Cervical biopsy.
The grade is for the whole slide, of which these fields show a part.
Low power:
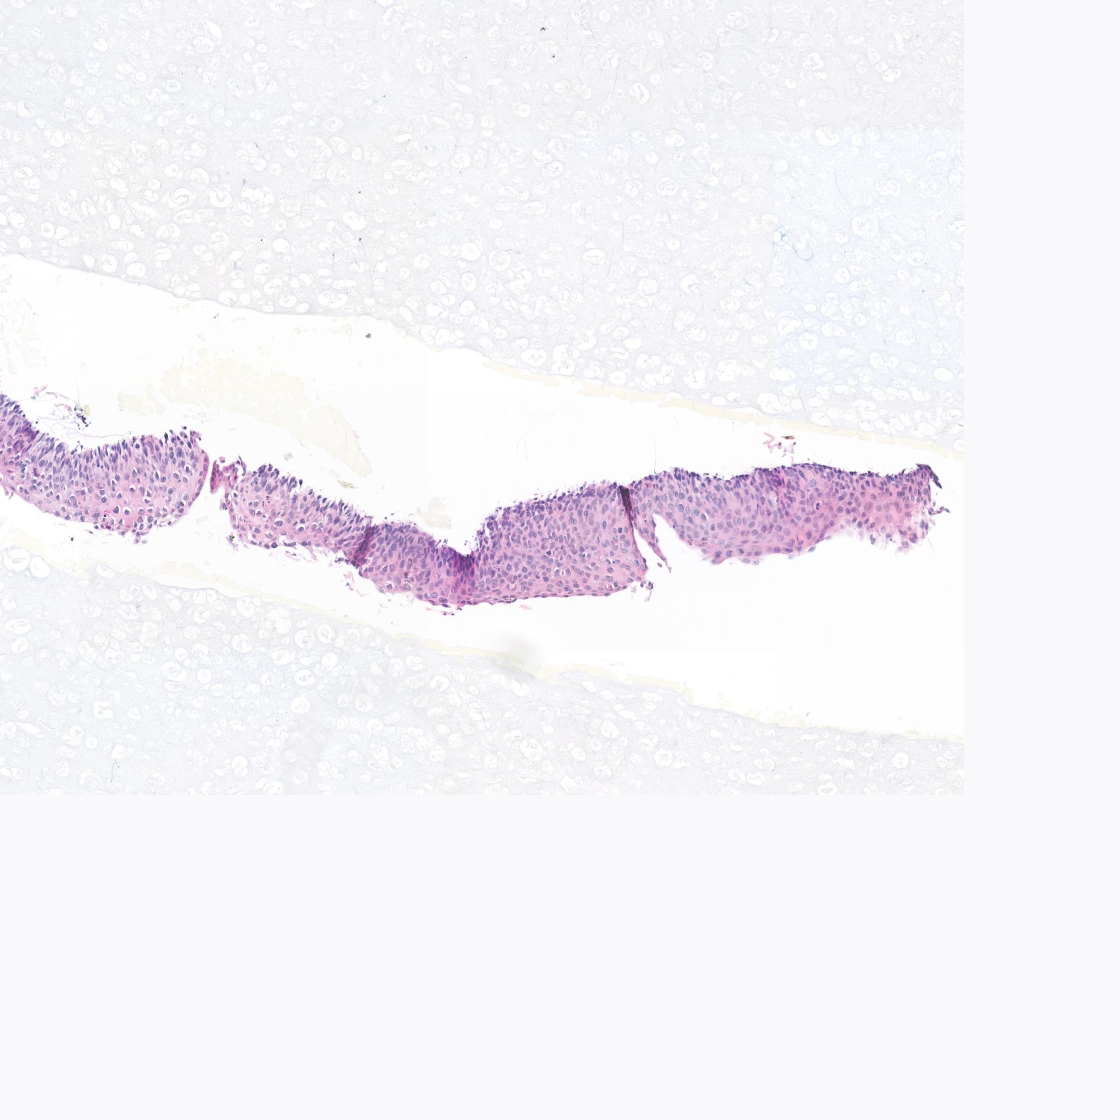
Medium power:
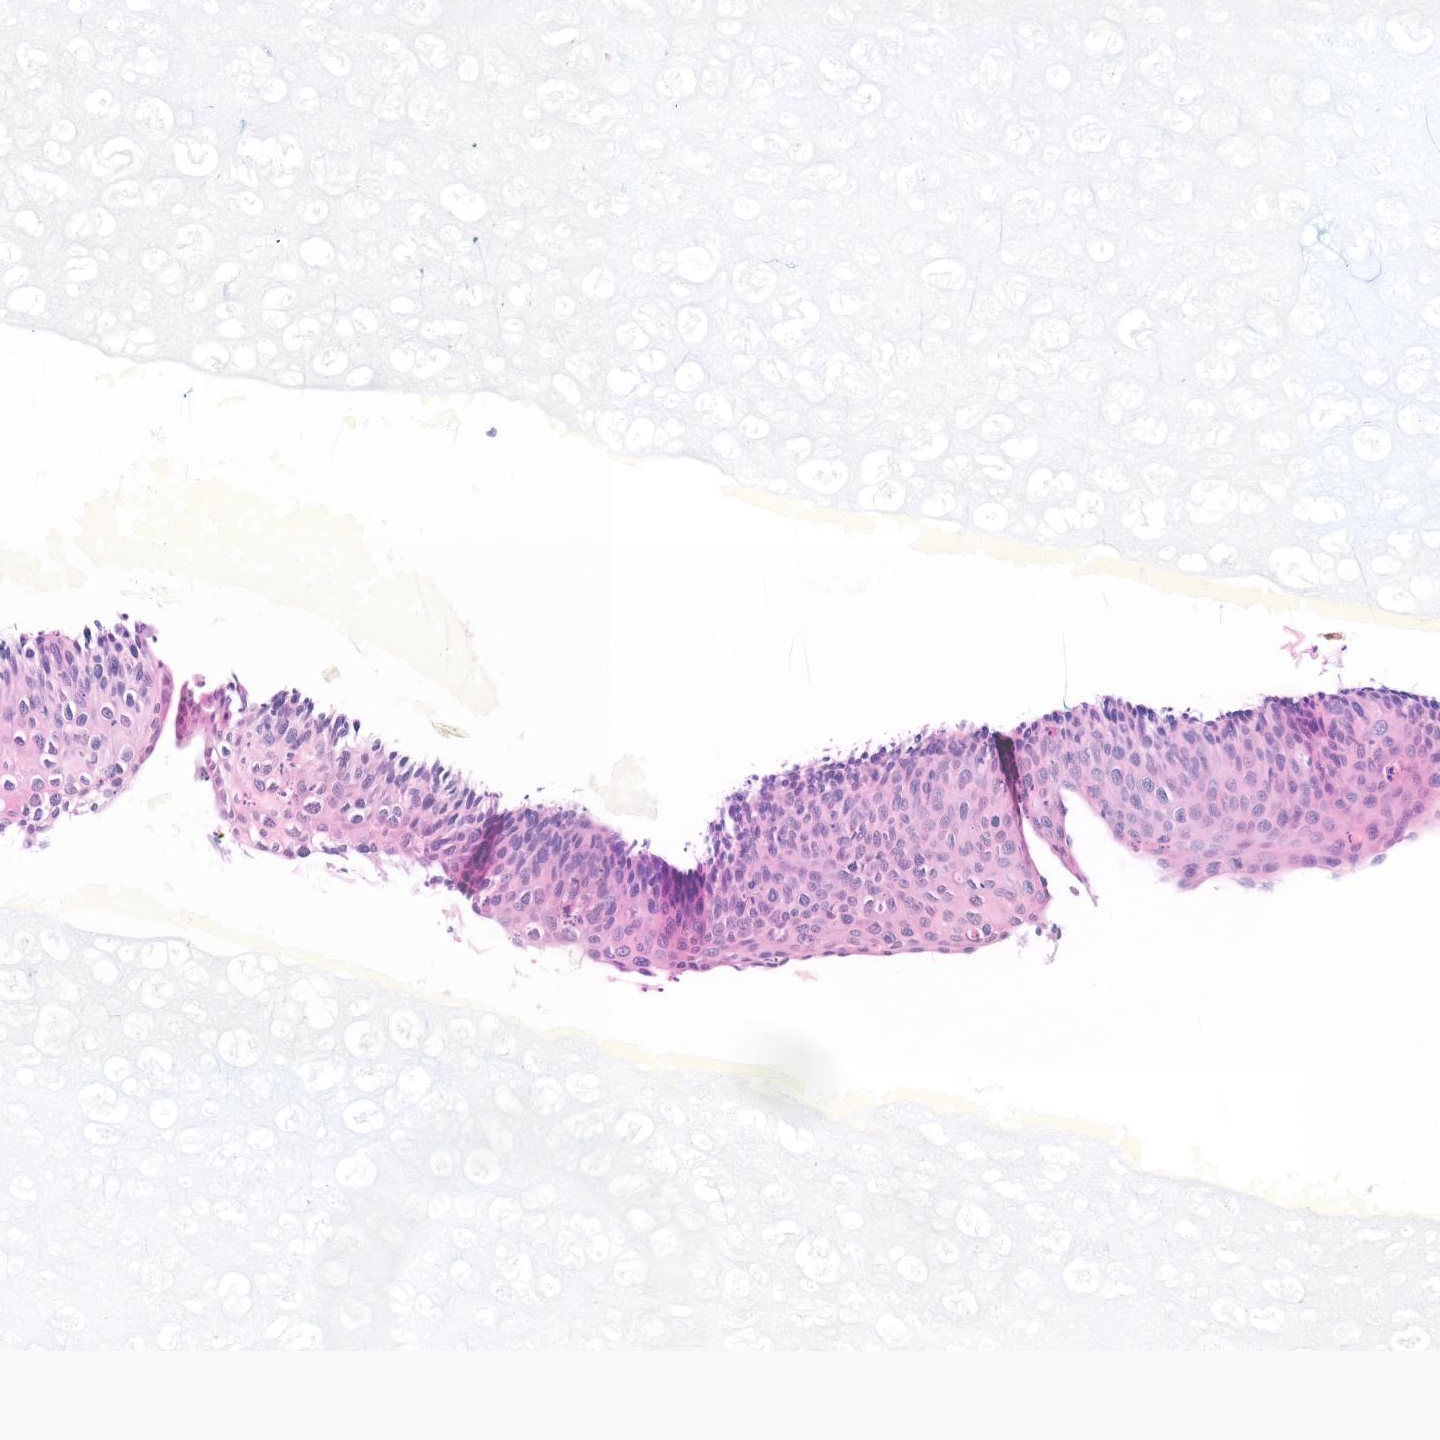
Most severe finding on the slide: HSIL (high-grade squamous intraepithelial lesion).